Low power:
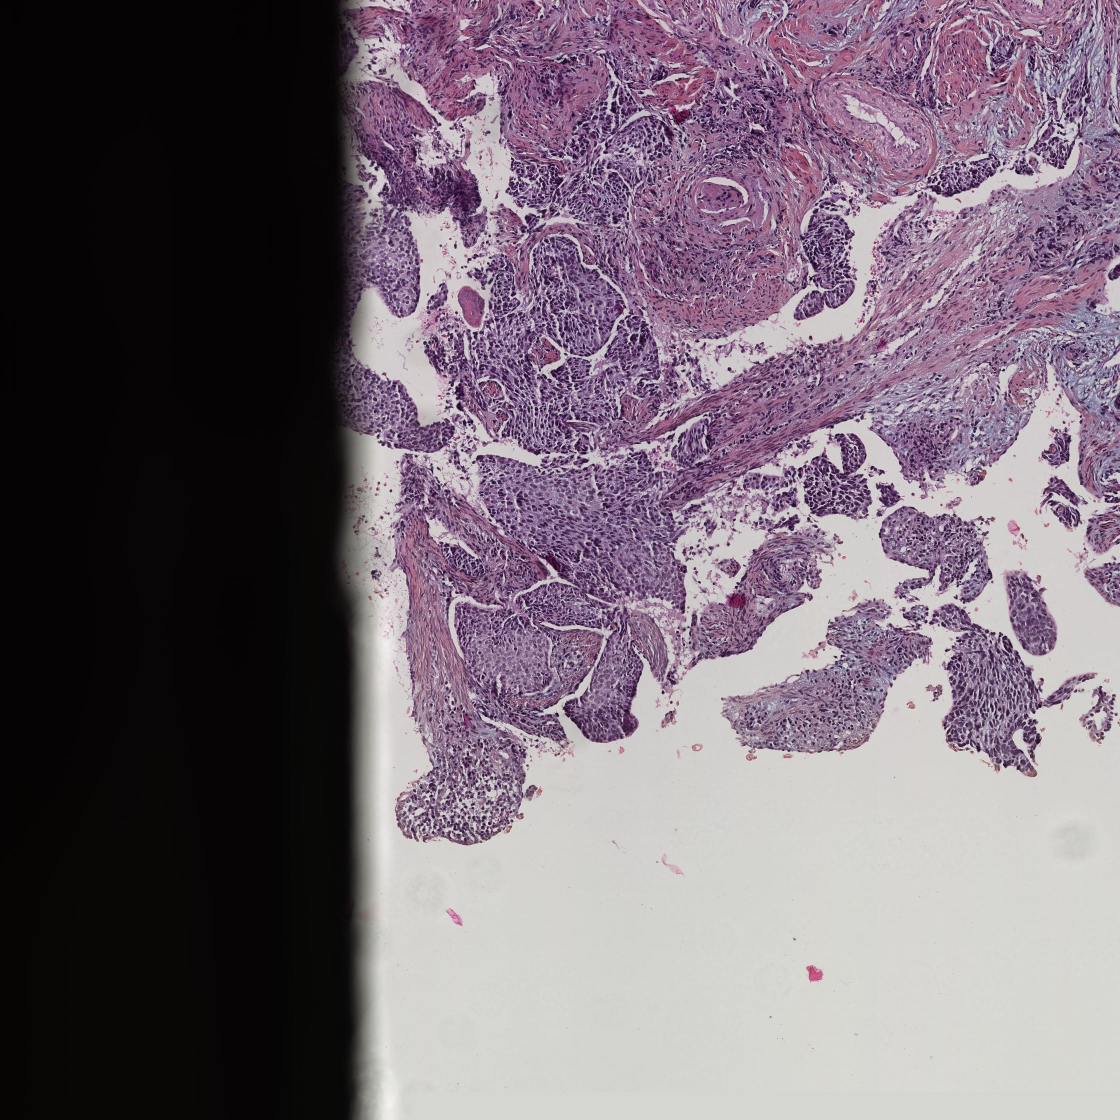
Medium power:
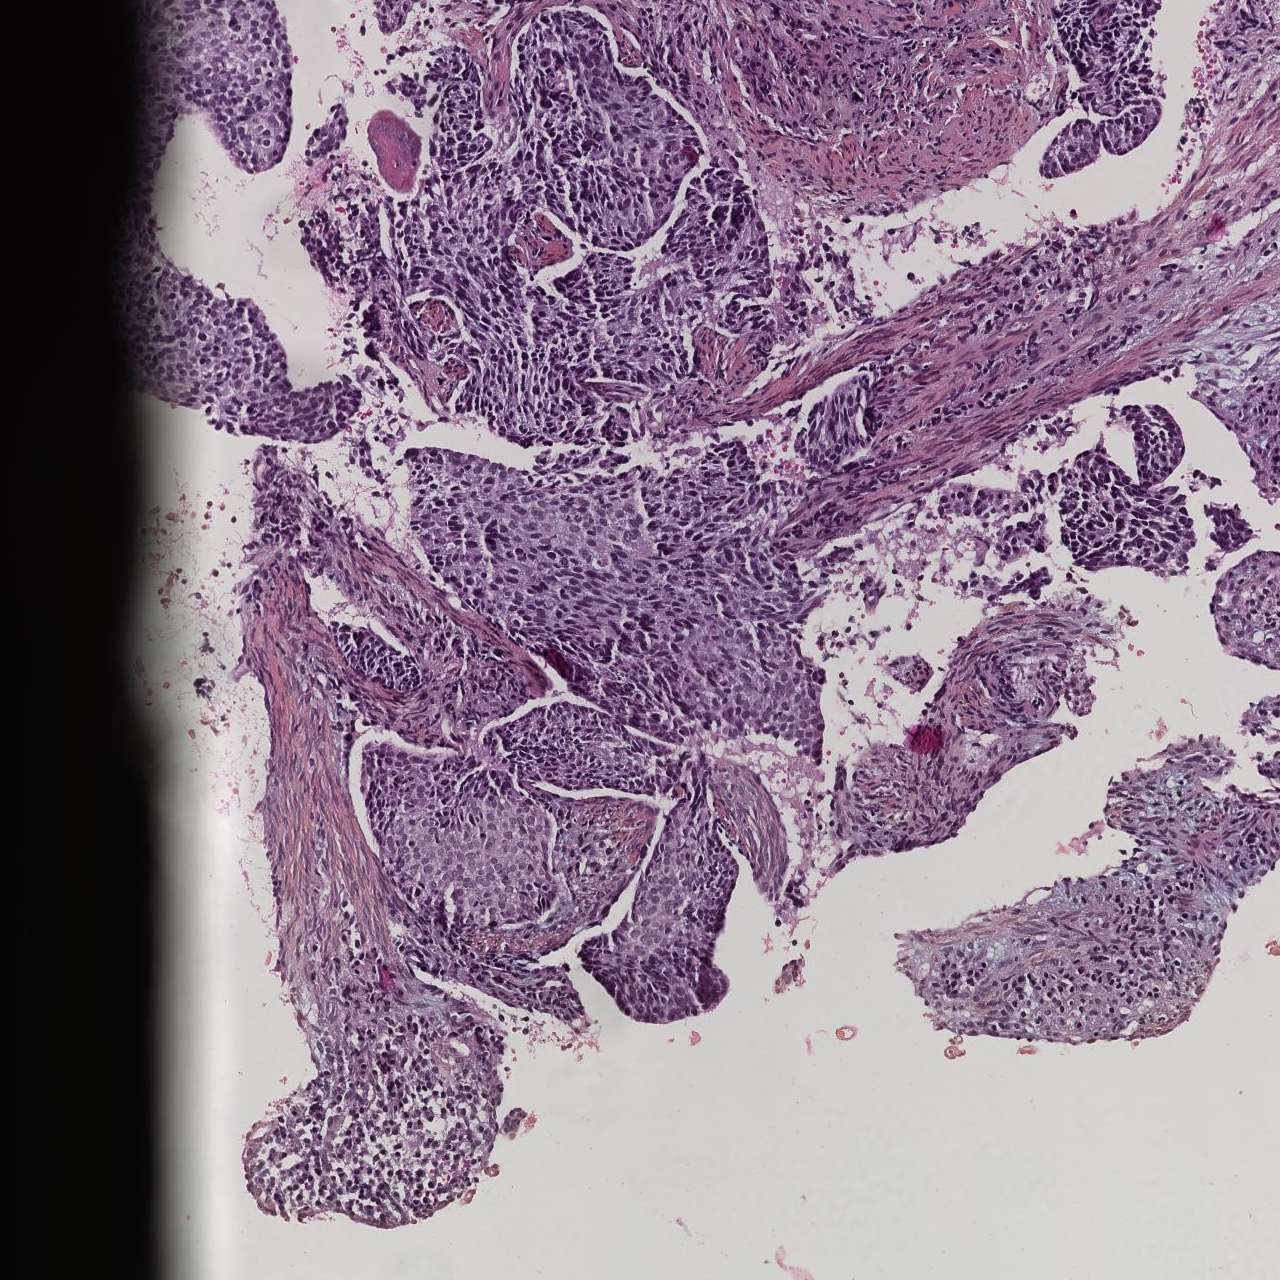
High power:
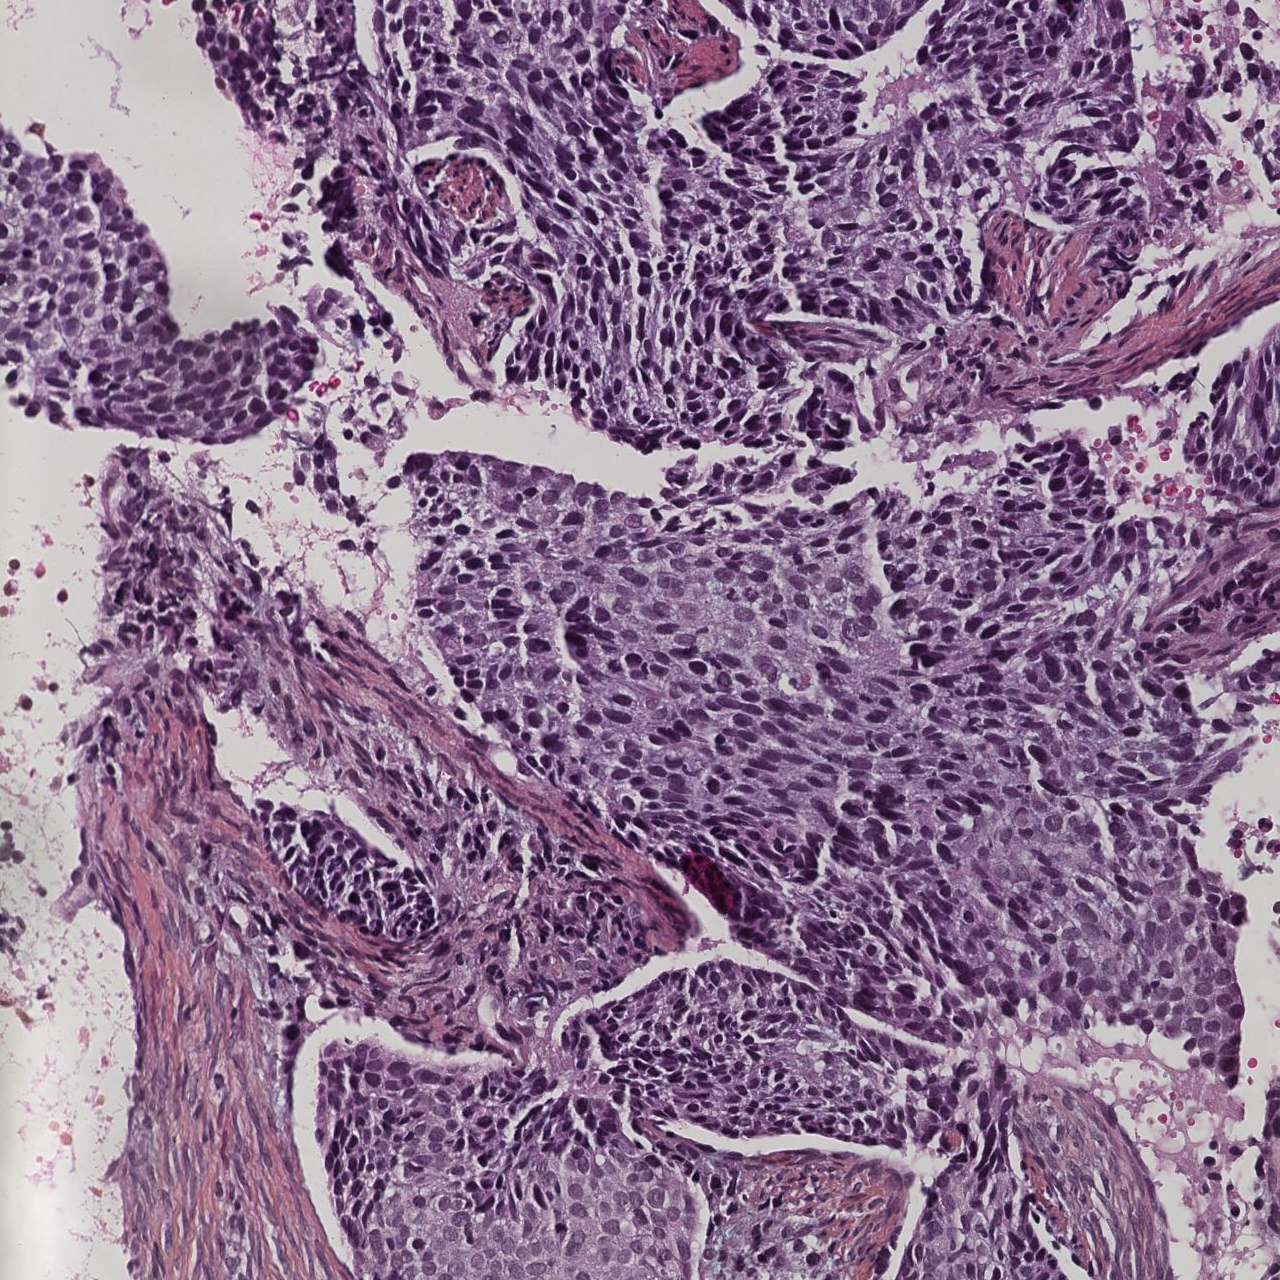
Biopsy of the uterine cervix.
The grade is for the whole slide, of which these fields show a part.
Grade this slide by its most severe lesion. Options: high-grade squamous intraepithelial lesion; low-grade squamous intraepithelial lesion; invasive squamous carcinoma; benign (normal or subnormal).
Invasive squamous carcinoma.